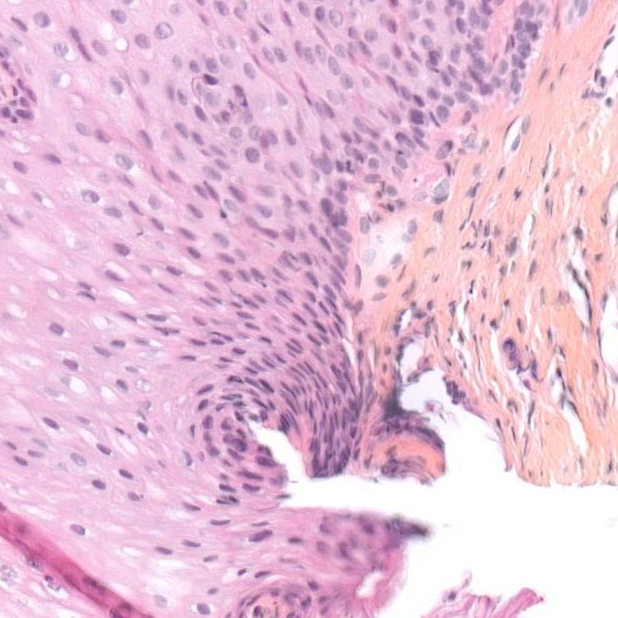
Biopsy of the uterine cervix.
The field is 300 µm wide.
Benign.